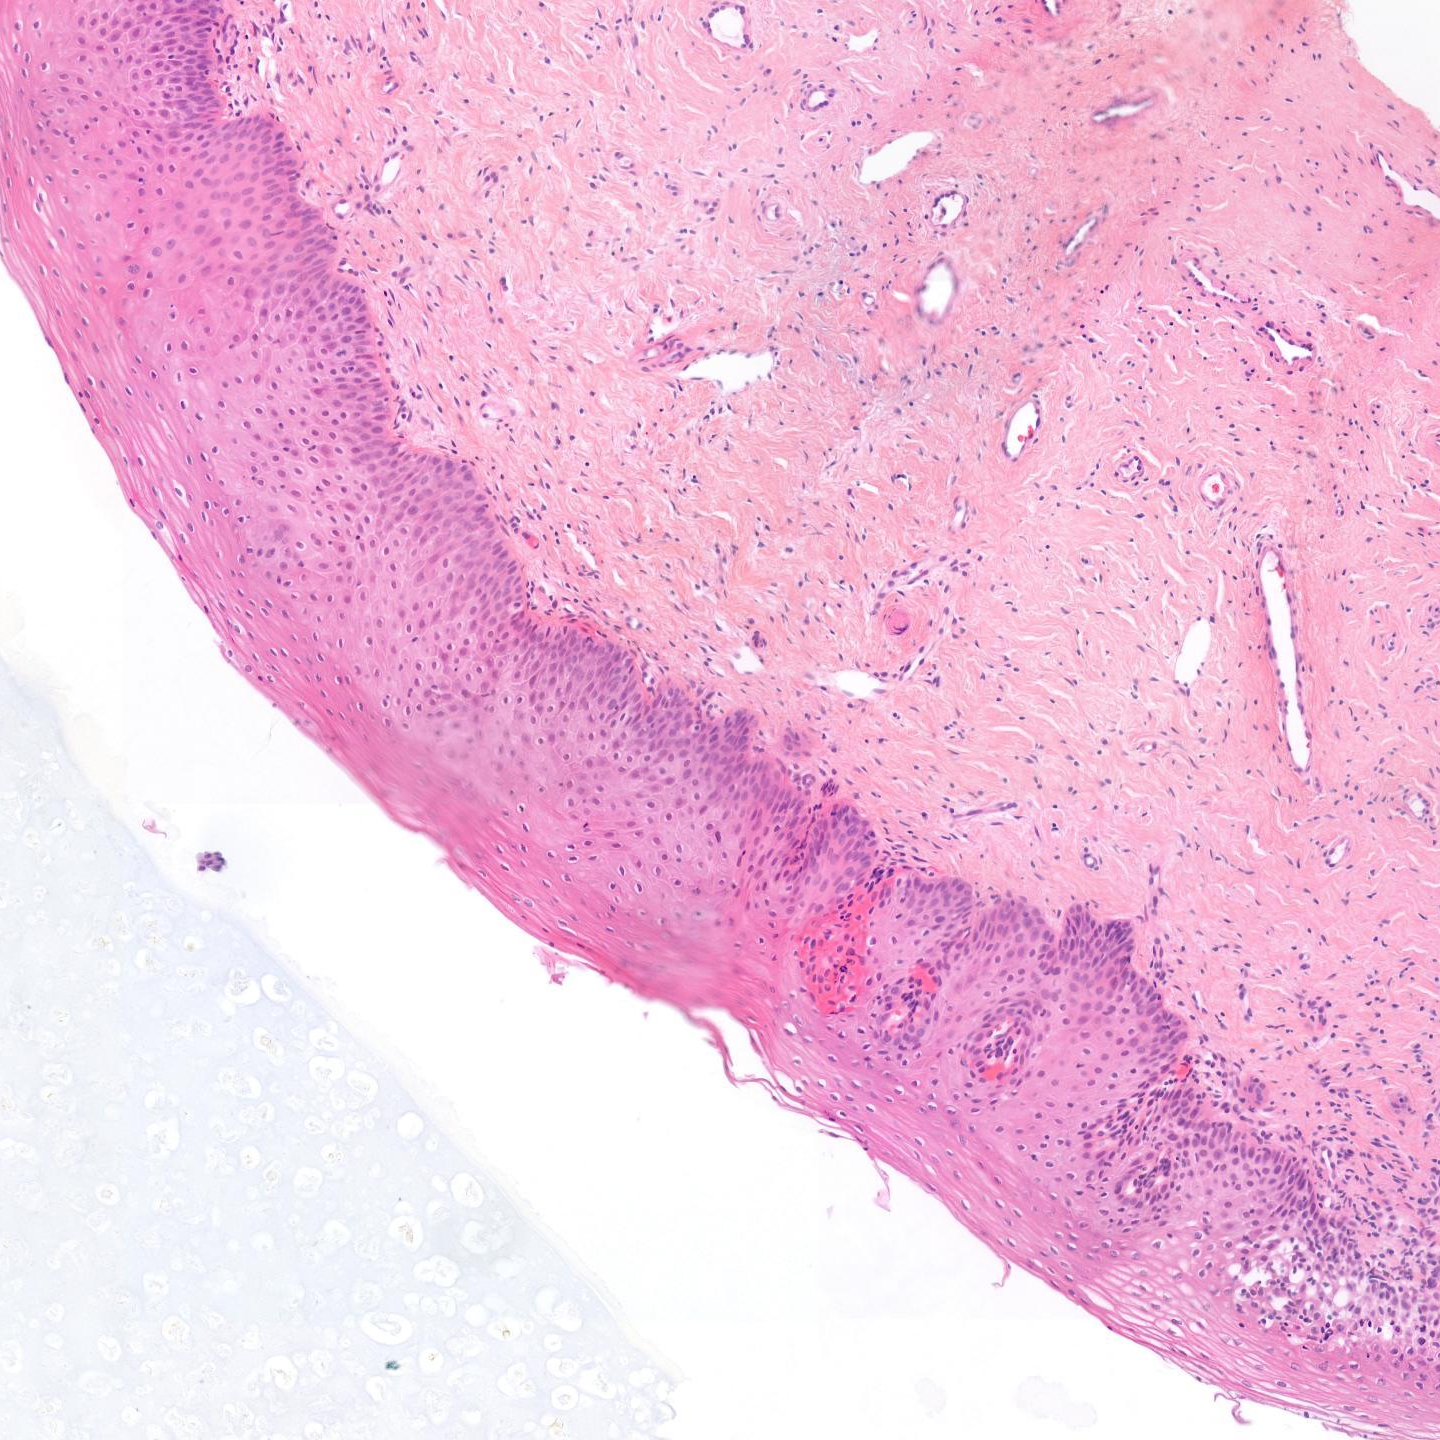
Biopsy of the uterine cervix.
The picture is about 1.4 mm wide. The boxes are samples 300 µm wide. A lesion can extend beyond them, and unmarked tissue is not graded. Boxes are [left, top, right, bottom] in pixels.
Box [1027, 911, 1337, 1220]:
Benign (normal or subnormal).
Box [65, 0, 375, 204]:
Benign (normal or subnormal).
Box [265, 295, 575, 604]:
Benign (normal or subnormal).
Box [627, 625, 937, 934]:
Benign (normal or subnormal).